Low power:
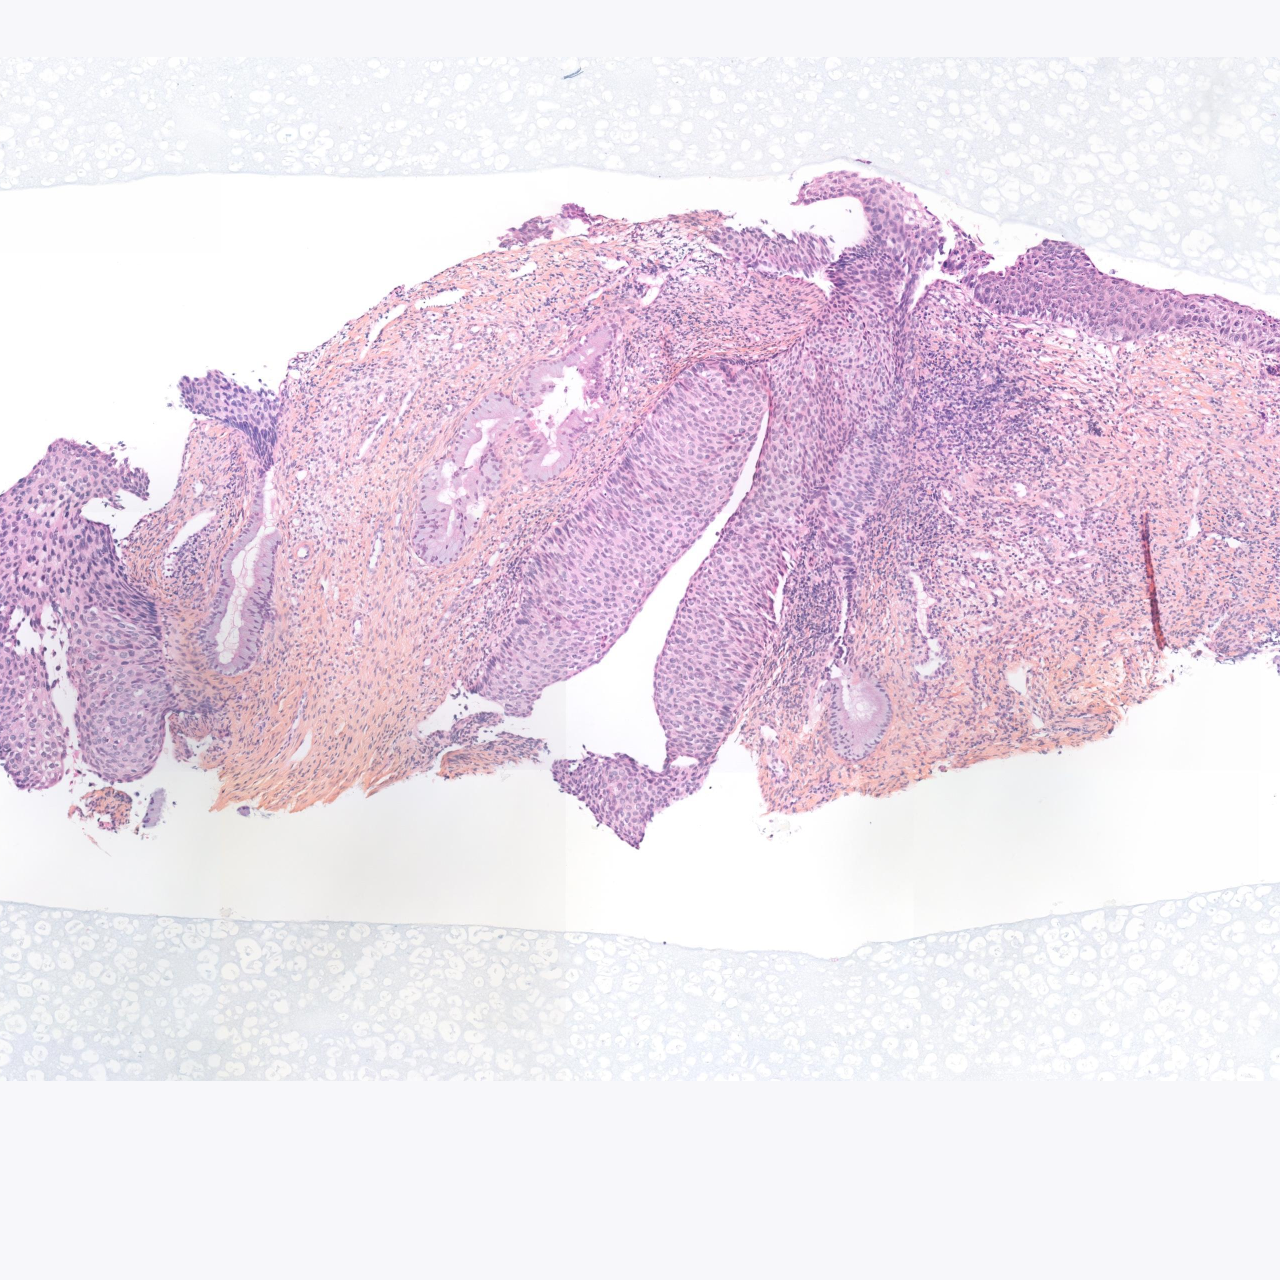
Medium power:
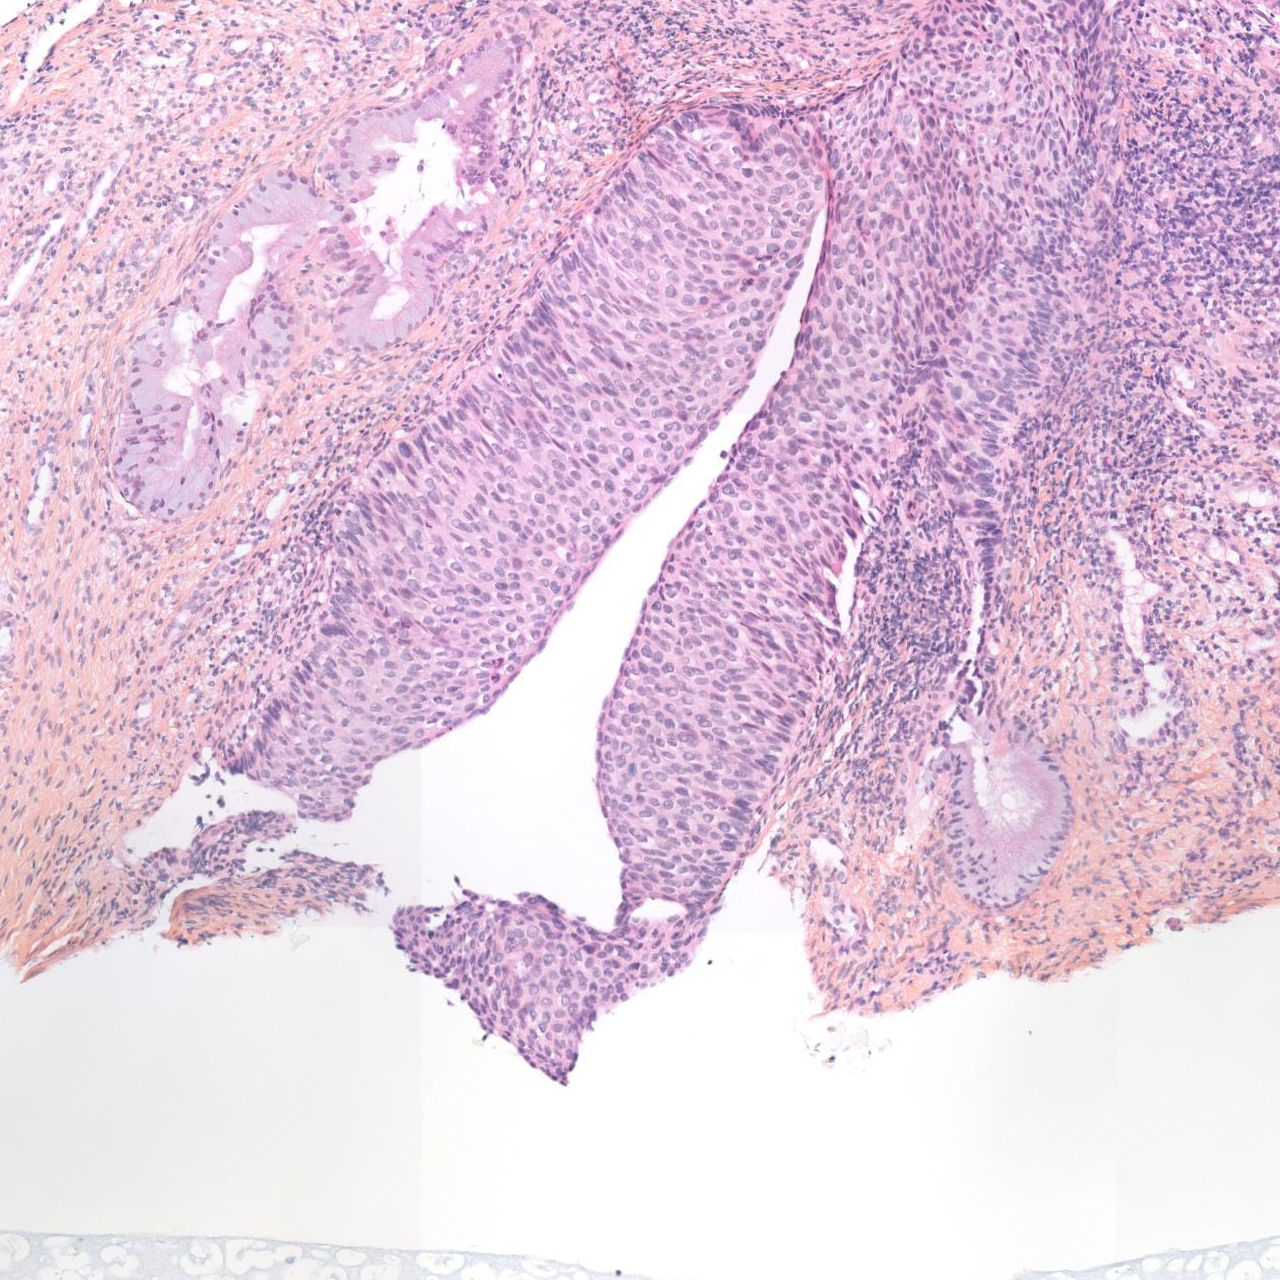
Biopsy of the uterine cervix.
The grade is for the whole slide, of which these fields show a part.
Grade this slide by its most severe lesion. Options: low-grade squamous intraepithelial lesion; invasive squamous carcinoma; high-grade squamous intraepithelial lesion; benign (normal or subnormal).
High-grade squamous intraepithelial lesion.